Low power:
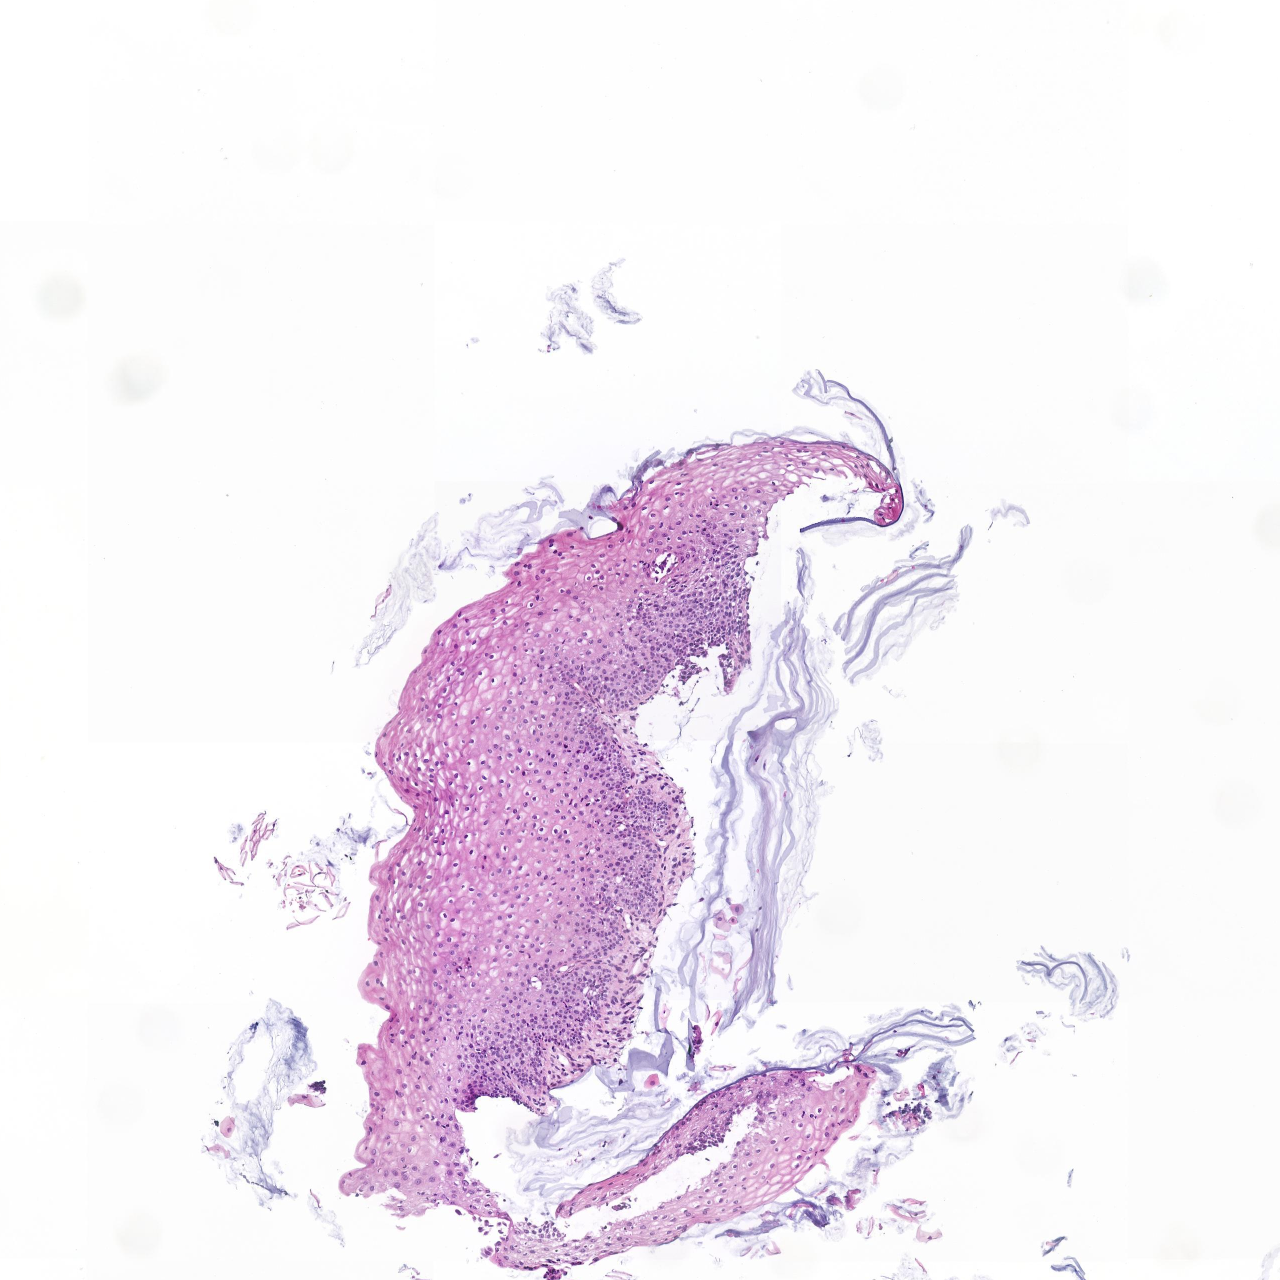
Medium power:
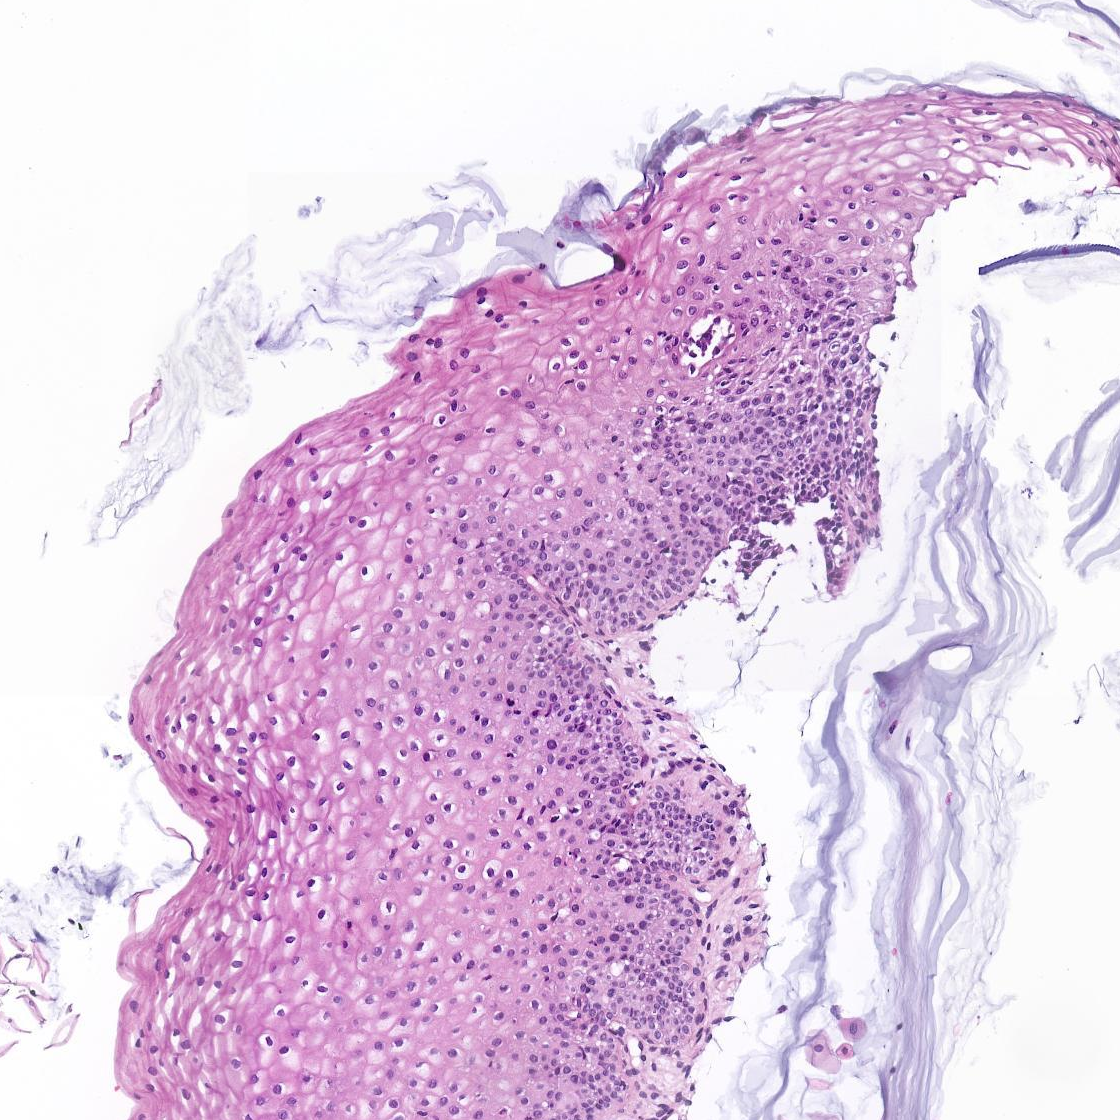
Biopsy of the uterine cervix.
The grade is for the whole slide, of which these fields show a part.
Slide grade: benign (normal or subnormal).